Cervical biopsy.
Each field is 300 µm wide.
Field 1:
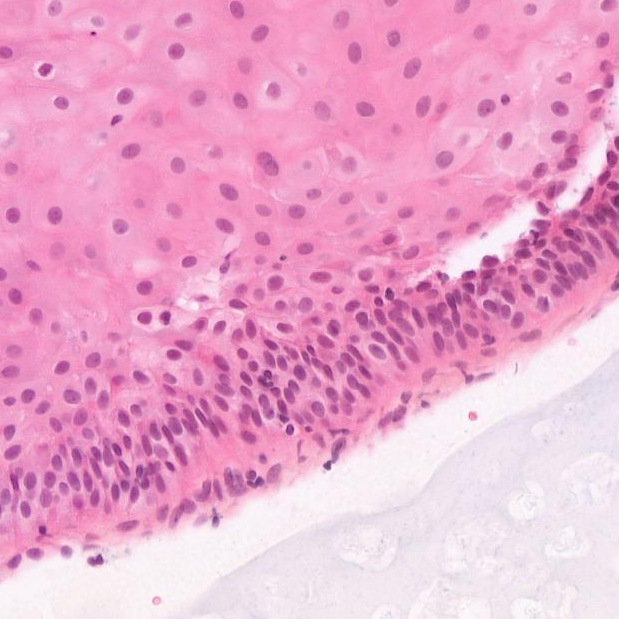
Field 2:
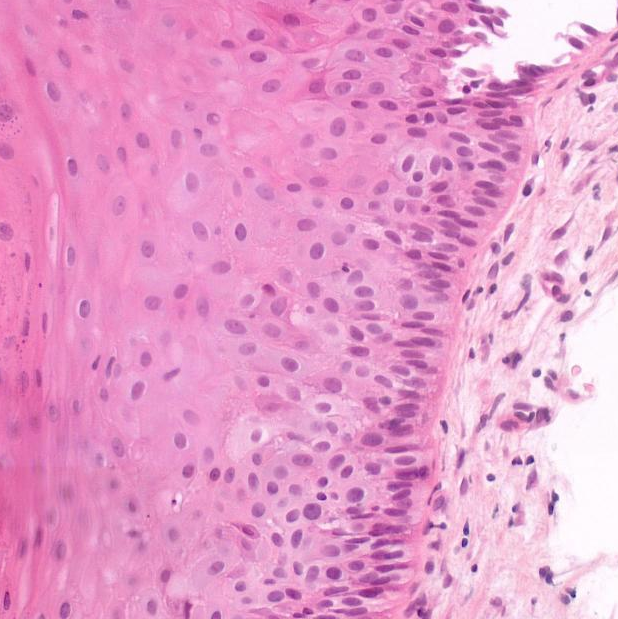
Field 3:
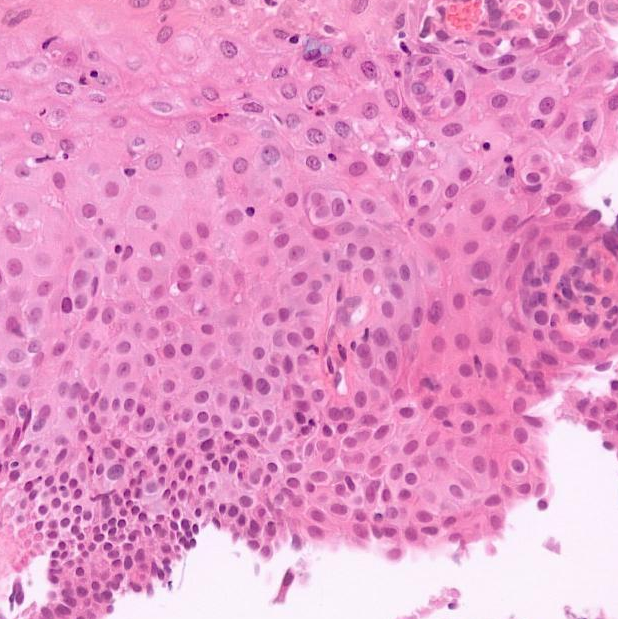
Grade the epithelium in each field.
Field 1: benign (normal or subnormal).
Field 2: benign (normal or subnormal).
Field 3: benign (normal or subnormal).